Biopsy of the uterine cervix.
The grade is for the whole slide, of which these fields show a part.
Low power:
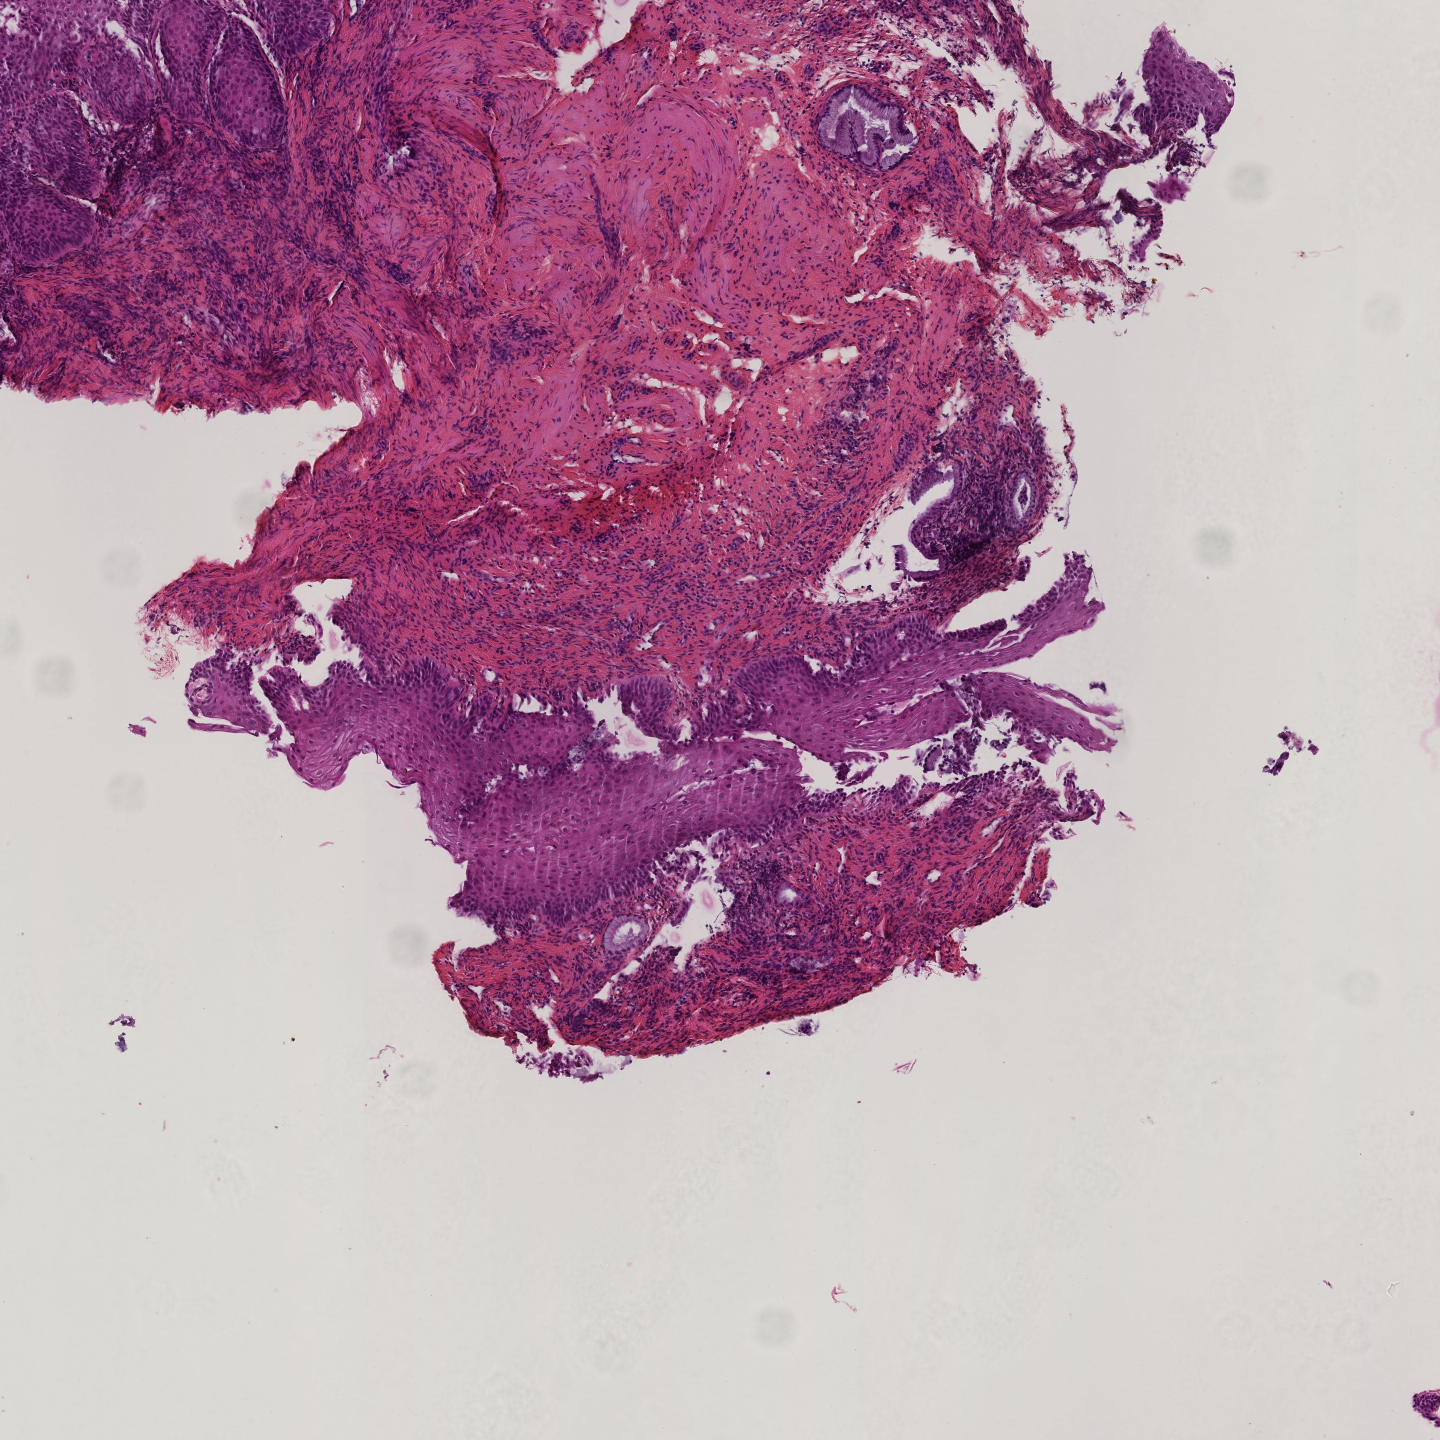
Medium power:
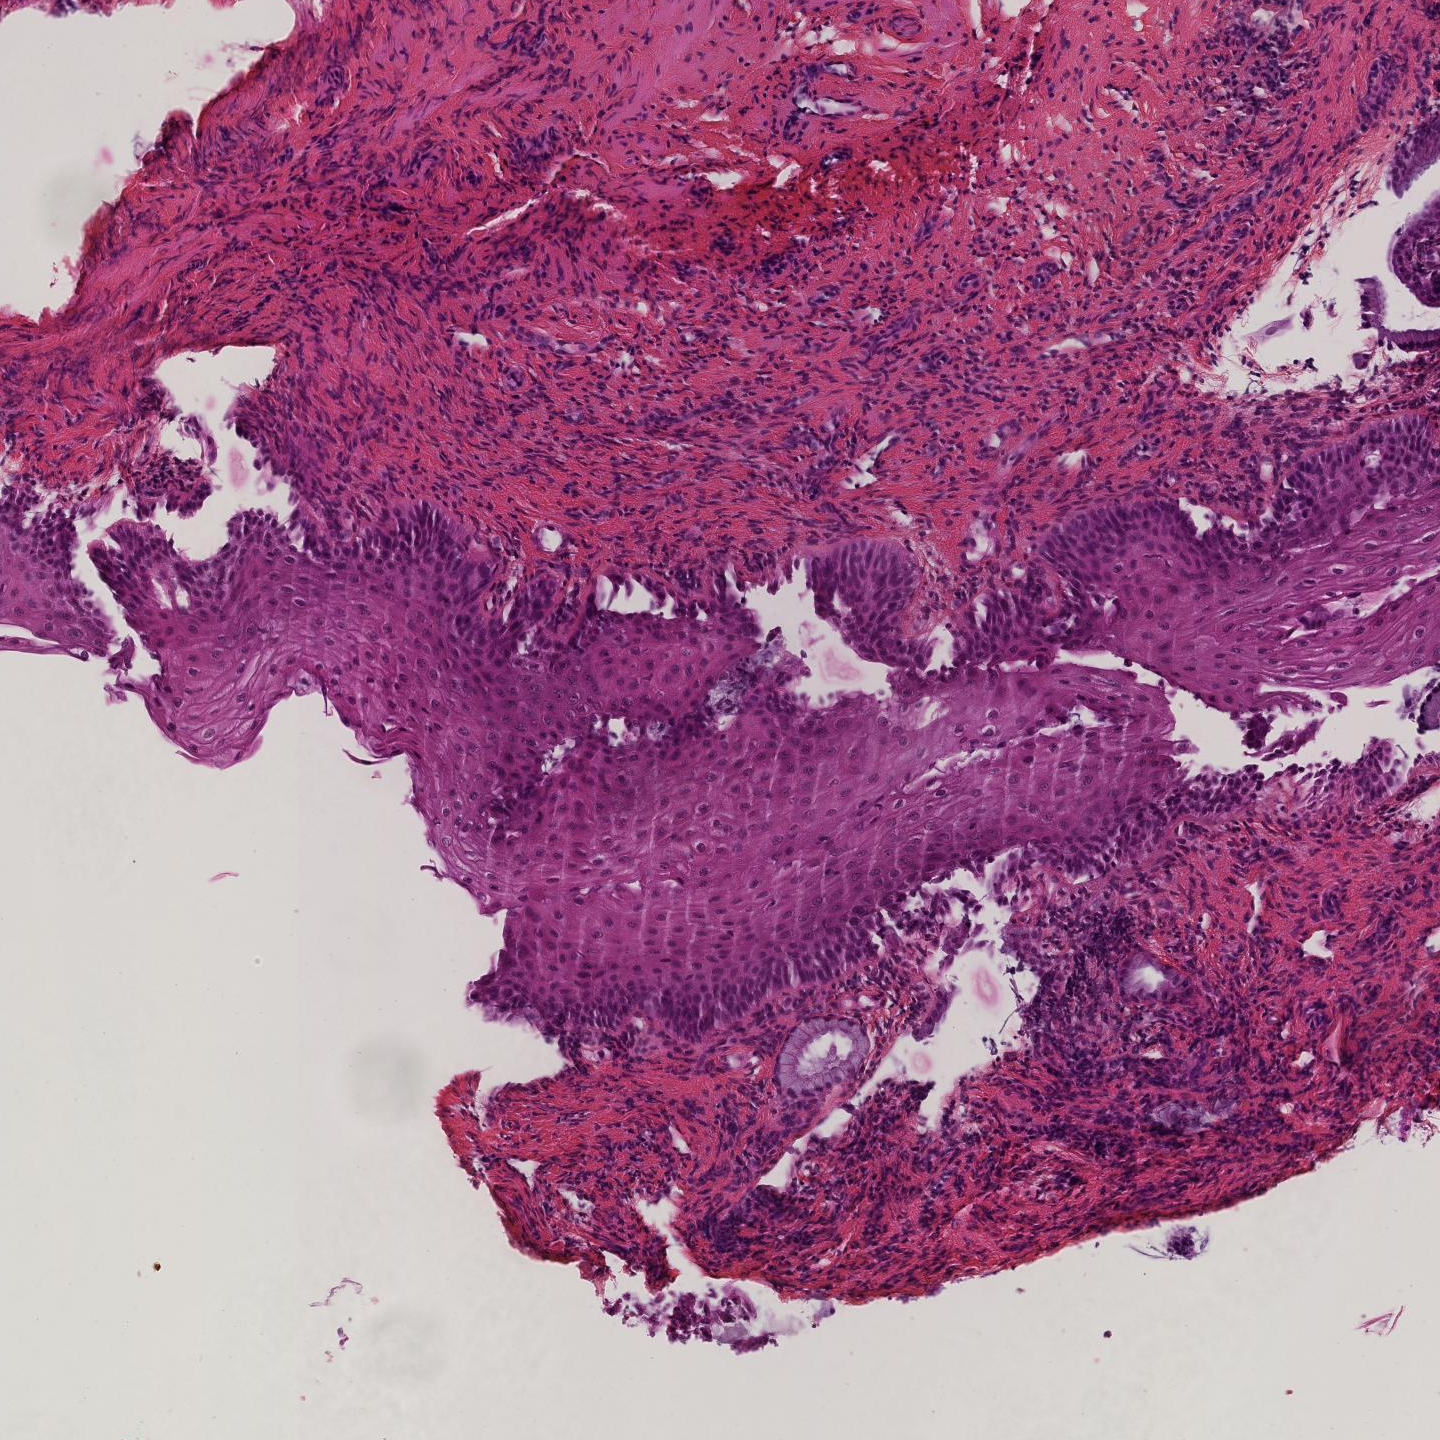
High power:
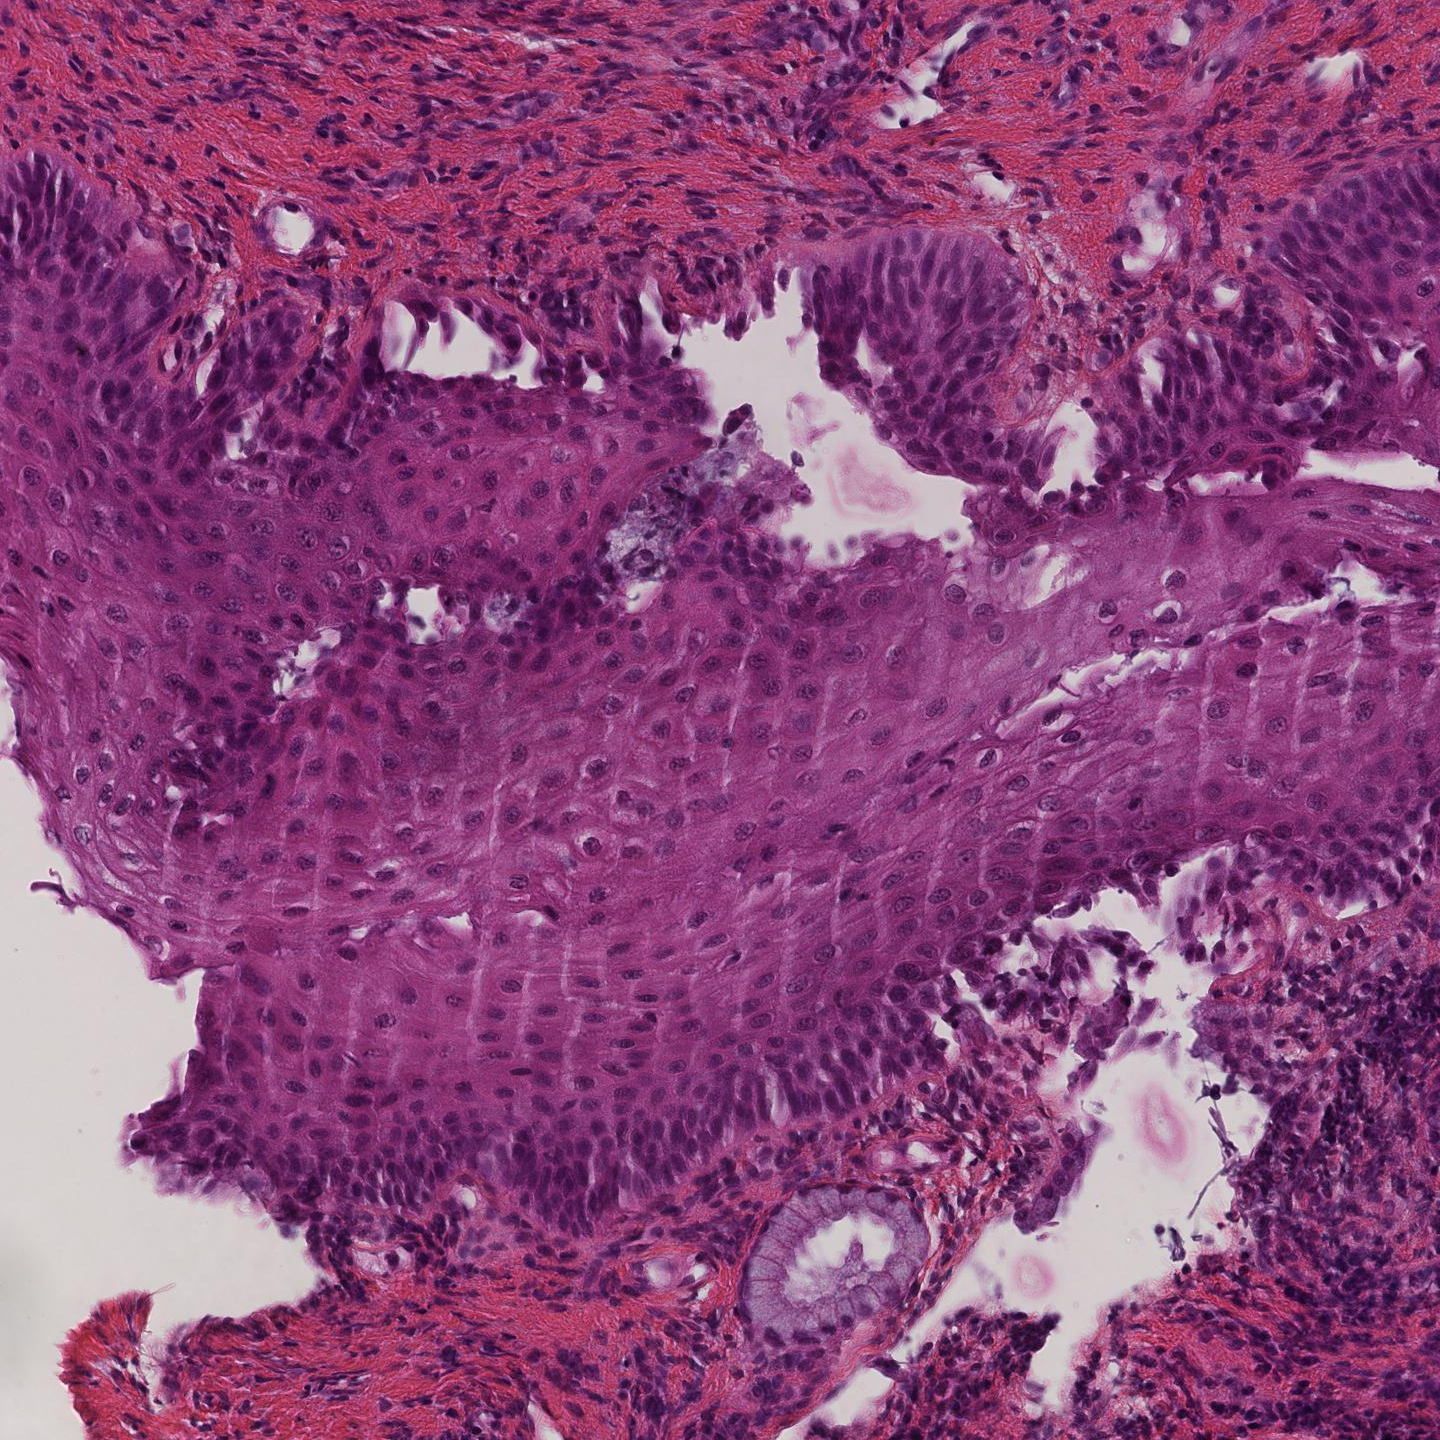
Benign (normal or subnormal).